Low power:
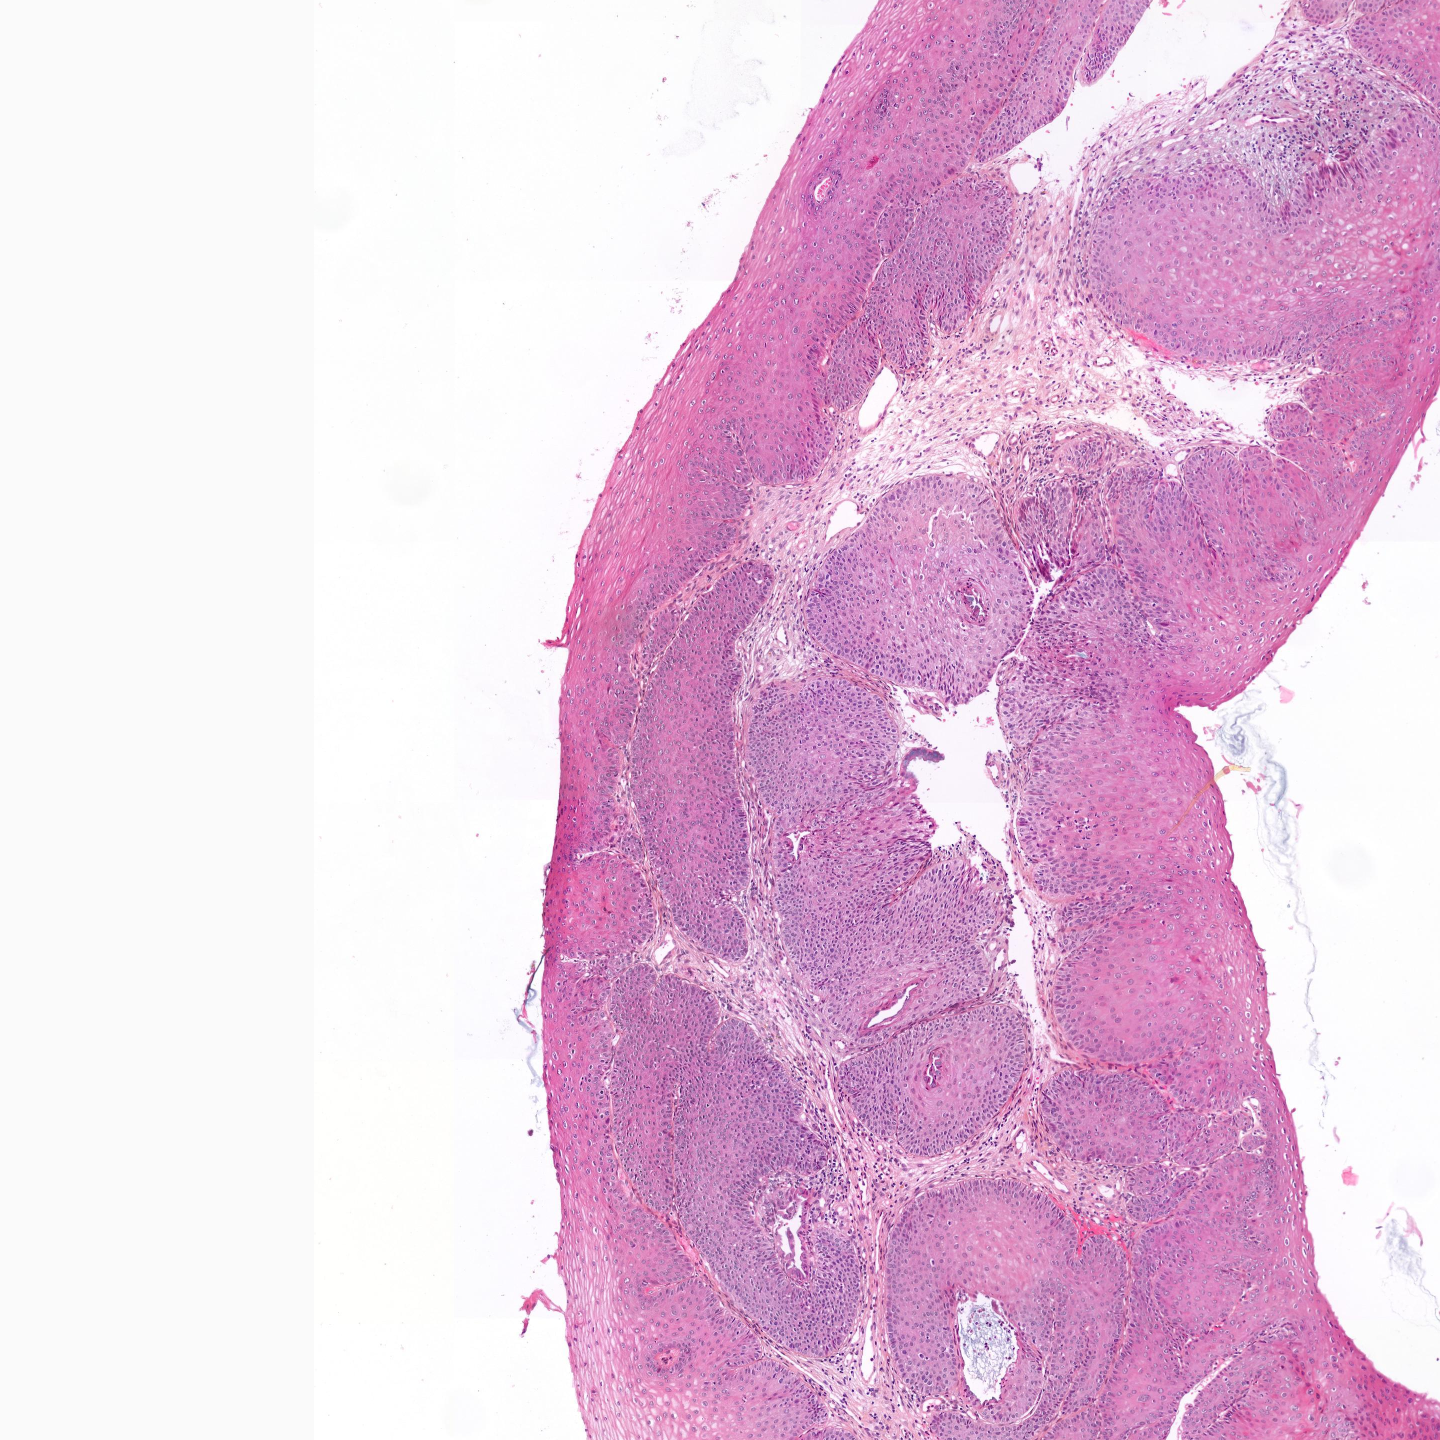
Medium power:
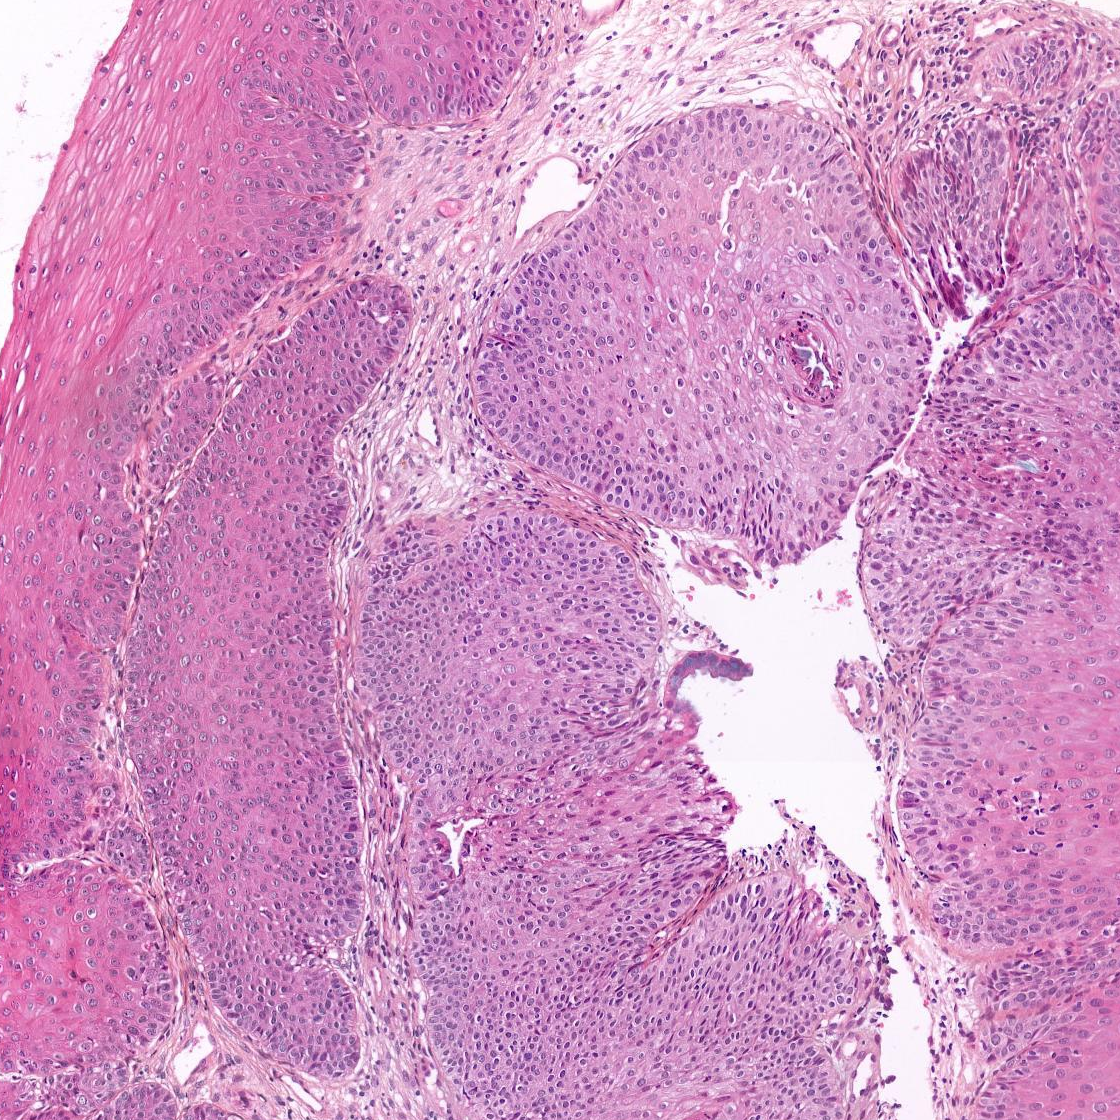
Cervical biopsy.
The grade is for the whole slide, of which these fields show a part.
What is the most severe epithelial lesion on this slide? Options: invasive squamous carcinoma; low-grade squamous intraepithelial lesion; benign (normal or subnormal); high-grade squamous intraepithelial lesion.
High-grade squamous intraepithelial lesion.